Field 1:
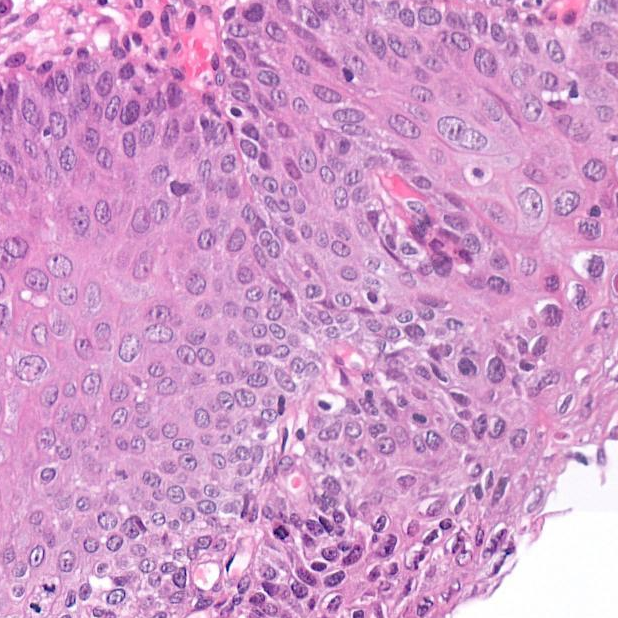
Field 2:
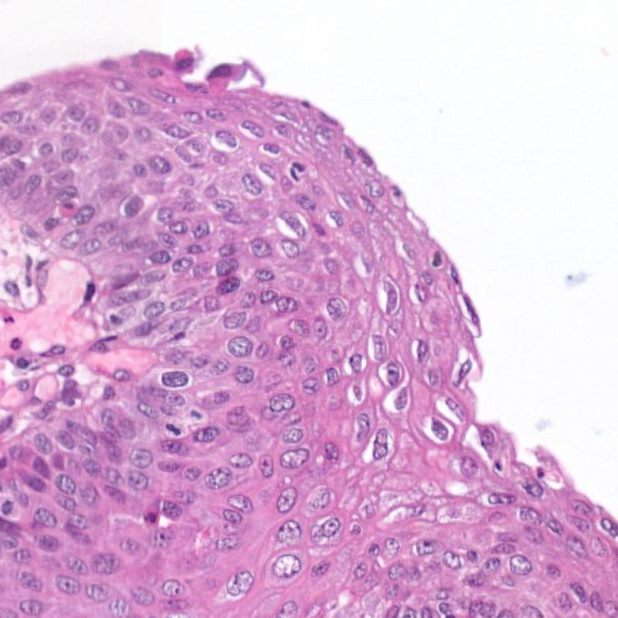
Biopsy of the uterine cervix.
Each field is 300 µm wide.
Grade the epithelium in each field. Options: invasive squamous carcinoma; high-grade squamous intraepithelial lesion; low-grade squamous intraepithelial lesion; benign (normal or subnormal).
Field 1: high-grade squamous intraepithelial lesion.
Field 2: high-grade squamous intraepithelial lesion.